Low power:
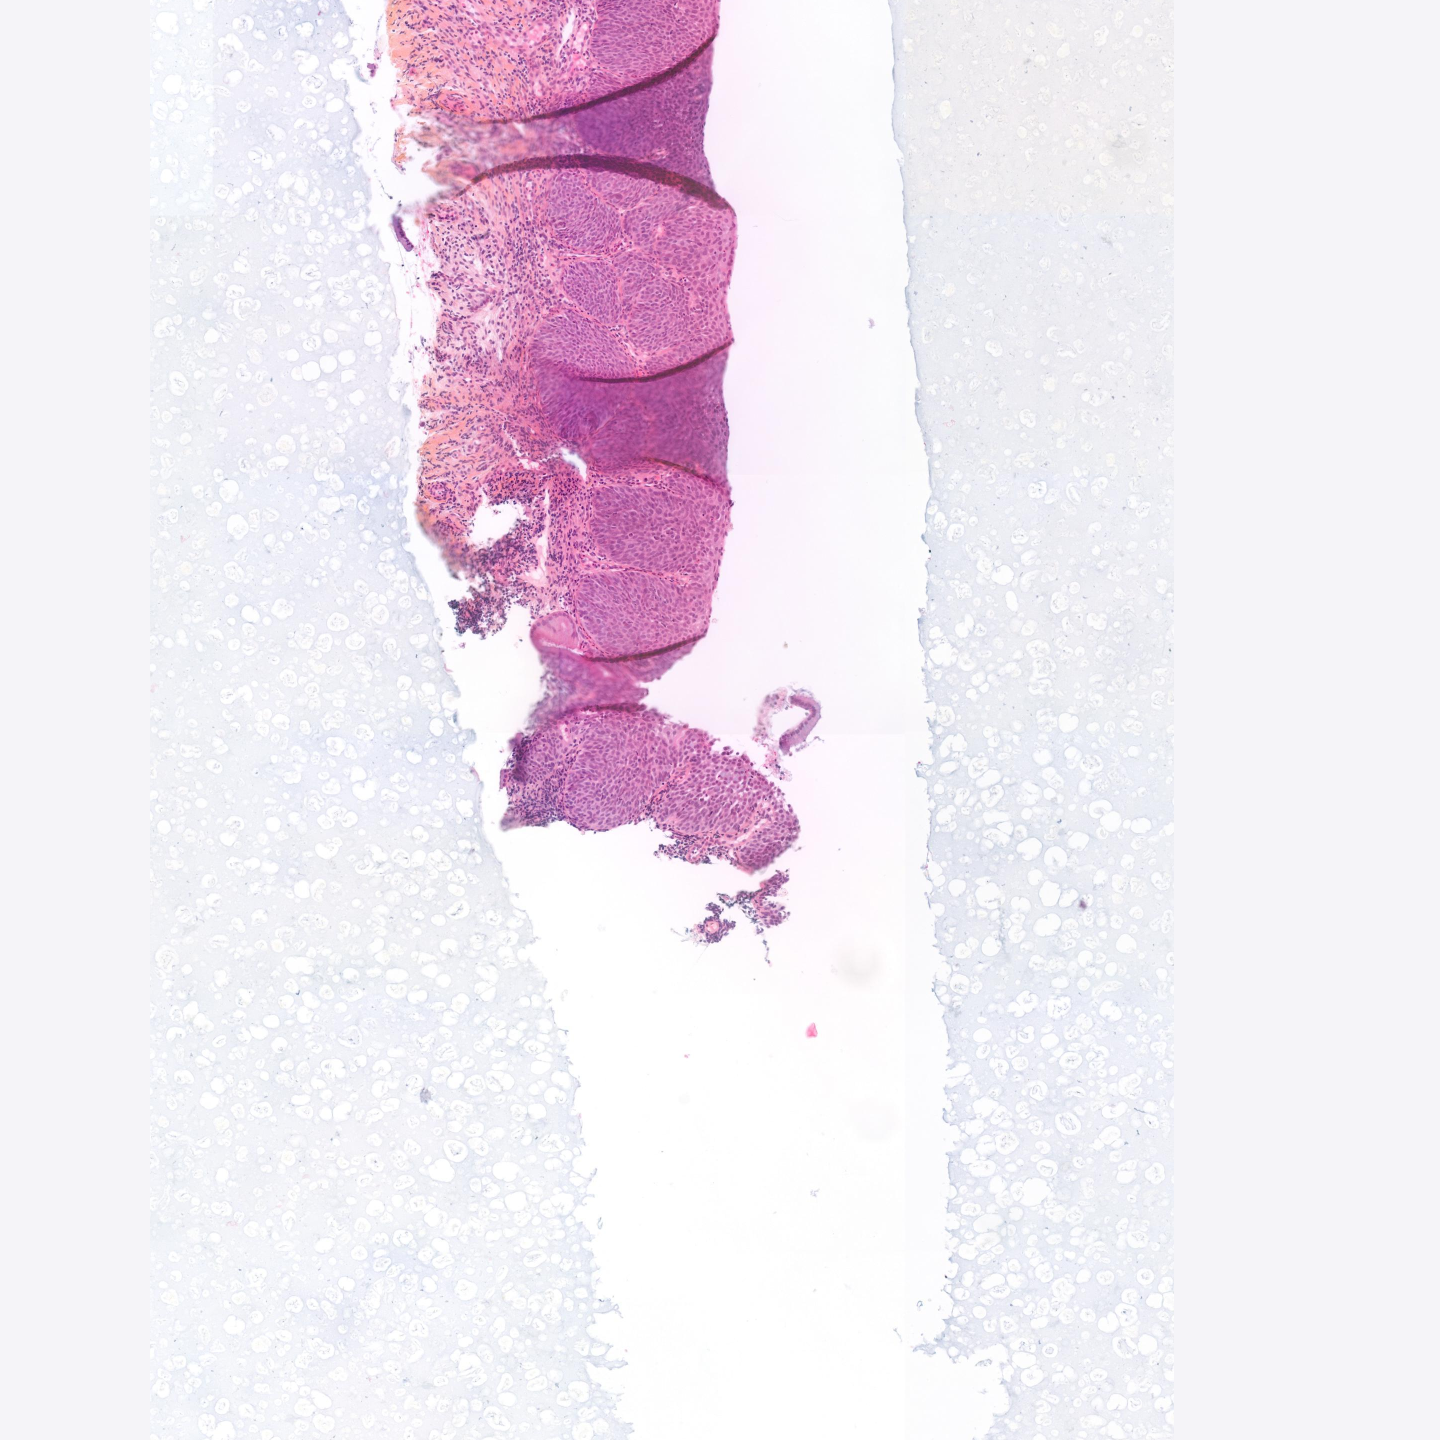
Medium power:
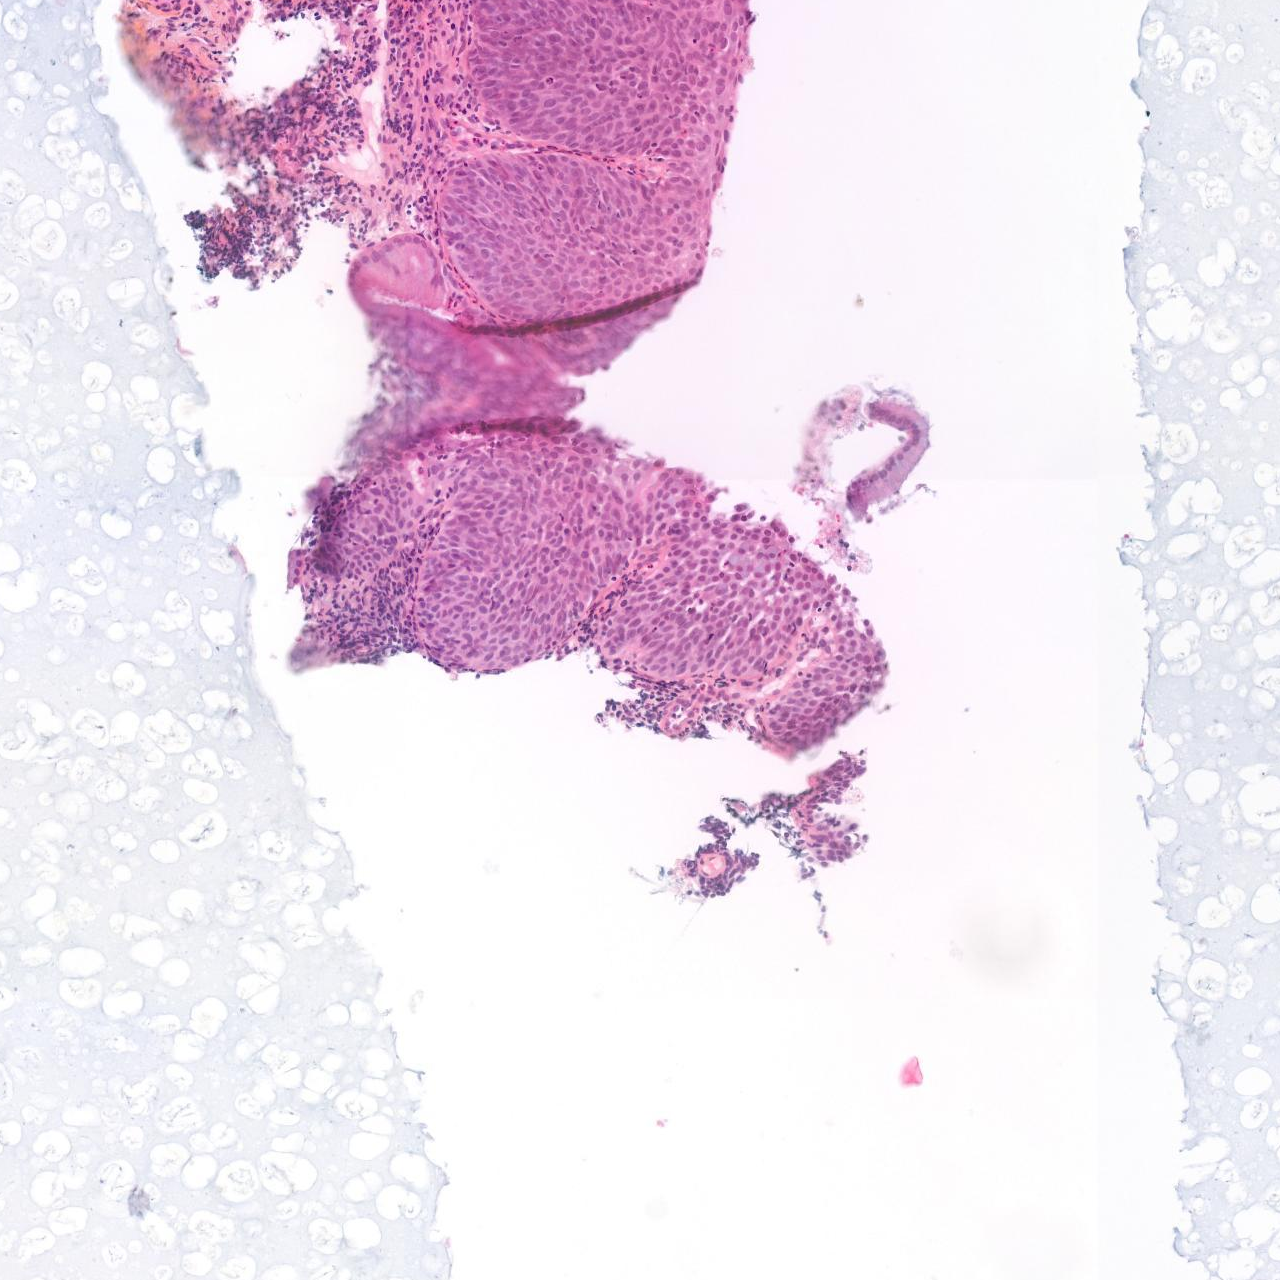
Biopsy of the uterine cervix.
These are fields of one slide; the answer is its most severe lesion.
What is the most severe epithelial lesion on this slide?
Slide grade: benign.